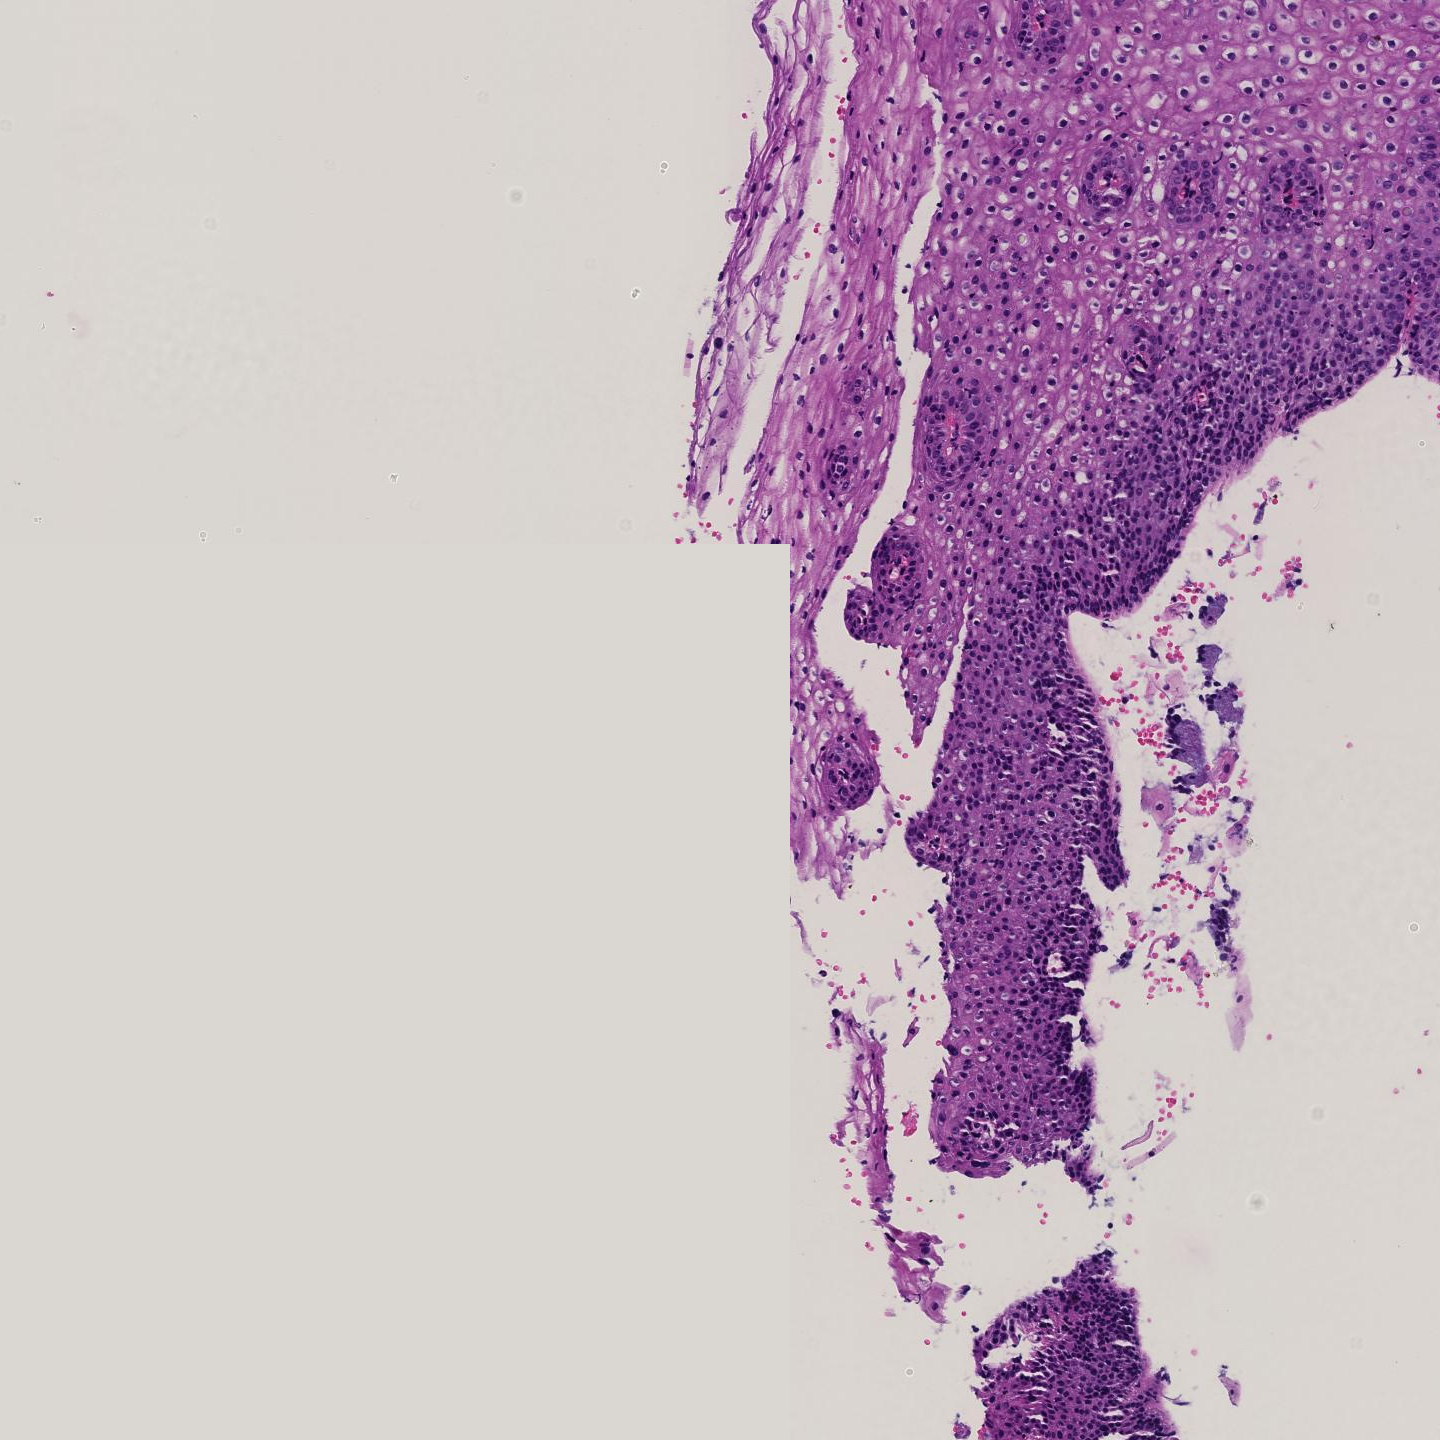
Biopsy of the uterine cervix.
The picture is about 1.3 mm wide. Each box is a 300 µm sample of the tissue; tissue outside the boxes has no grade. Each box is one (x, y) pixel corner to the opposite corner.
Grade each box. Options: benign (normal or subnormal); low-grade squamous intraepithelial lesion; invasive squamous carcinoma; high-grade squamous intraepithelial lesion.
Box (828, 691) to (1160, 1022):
Low-grade squamous intraepithelial lesion.
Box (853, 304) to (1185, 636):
Low-grade squamous intraepithelial lesion.
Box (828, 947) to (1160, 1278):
Low-grade squamous intraepithelial lesion.